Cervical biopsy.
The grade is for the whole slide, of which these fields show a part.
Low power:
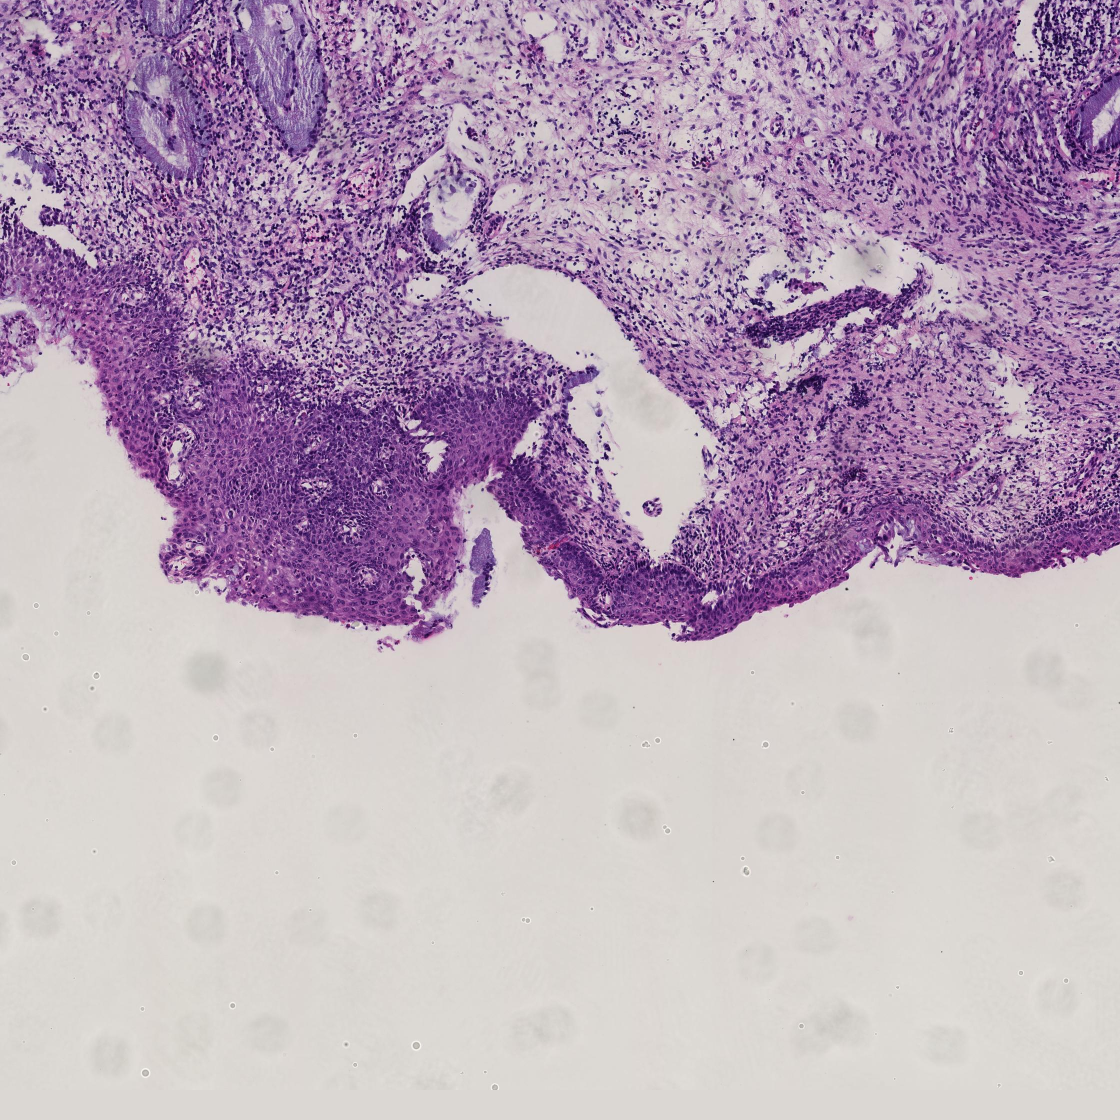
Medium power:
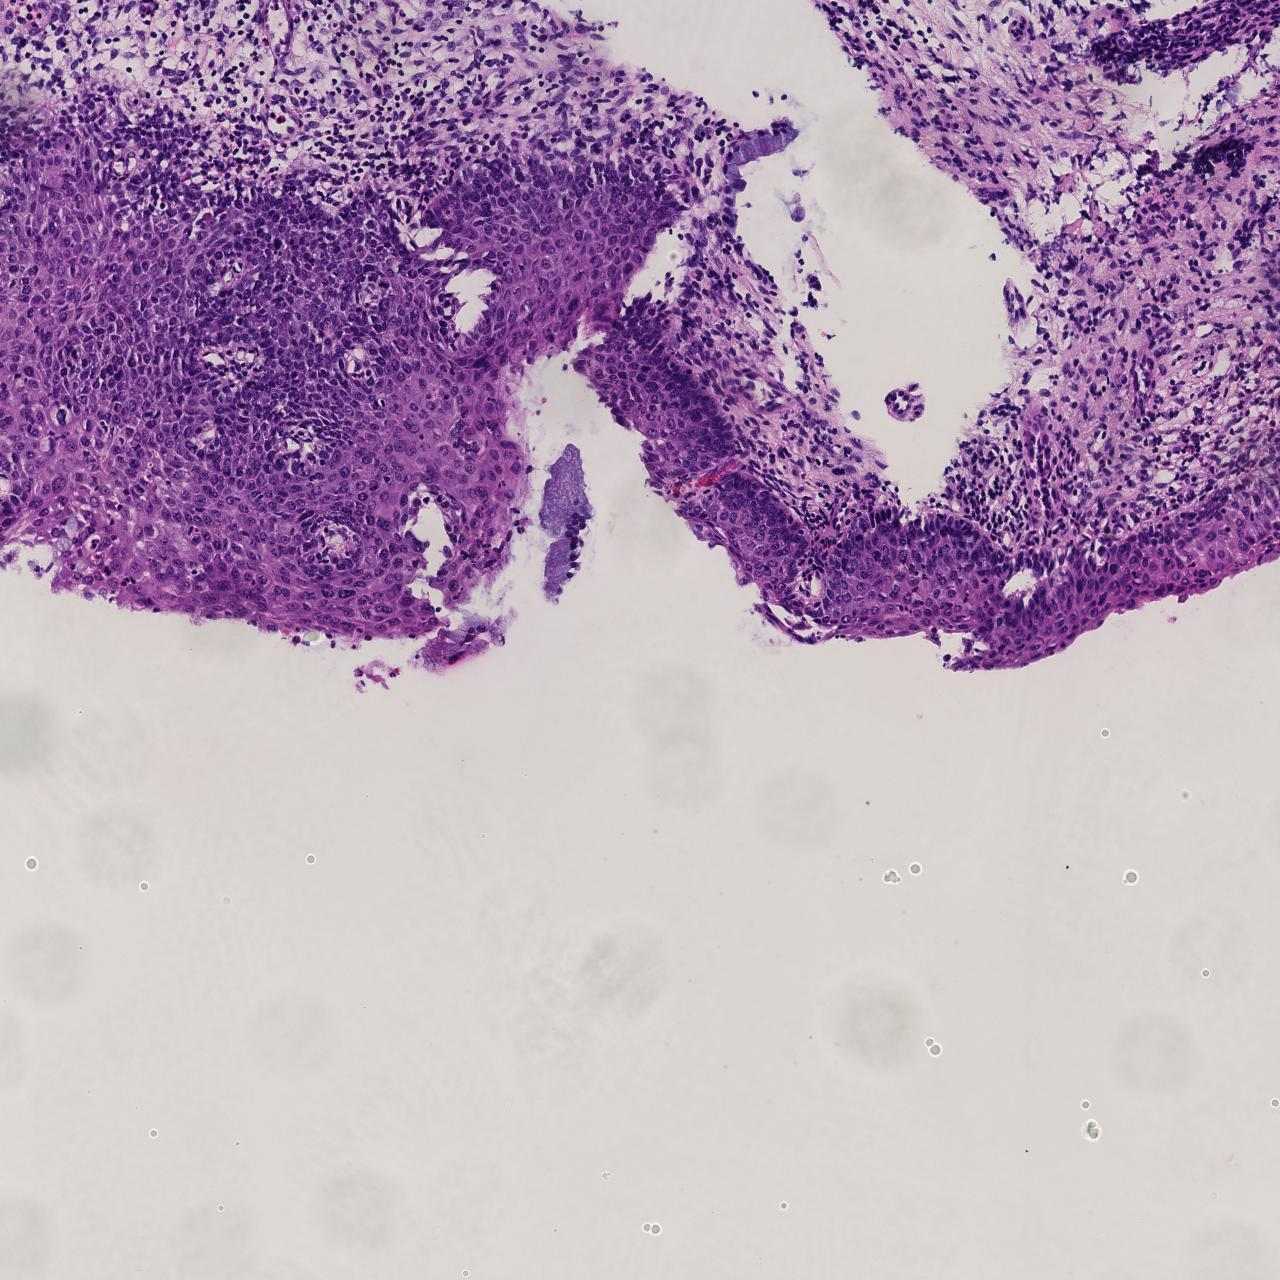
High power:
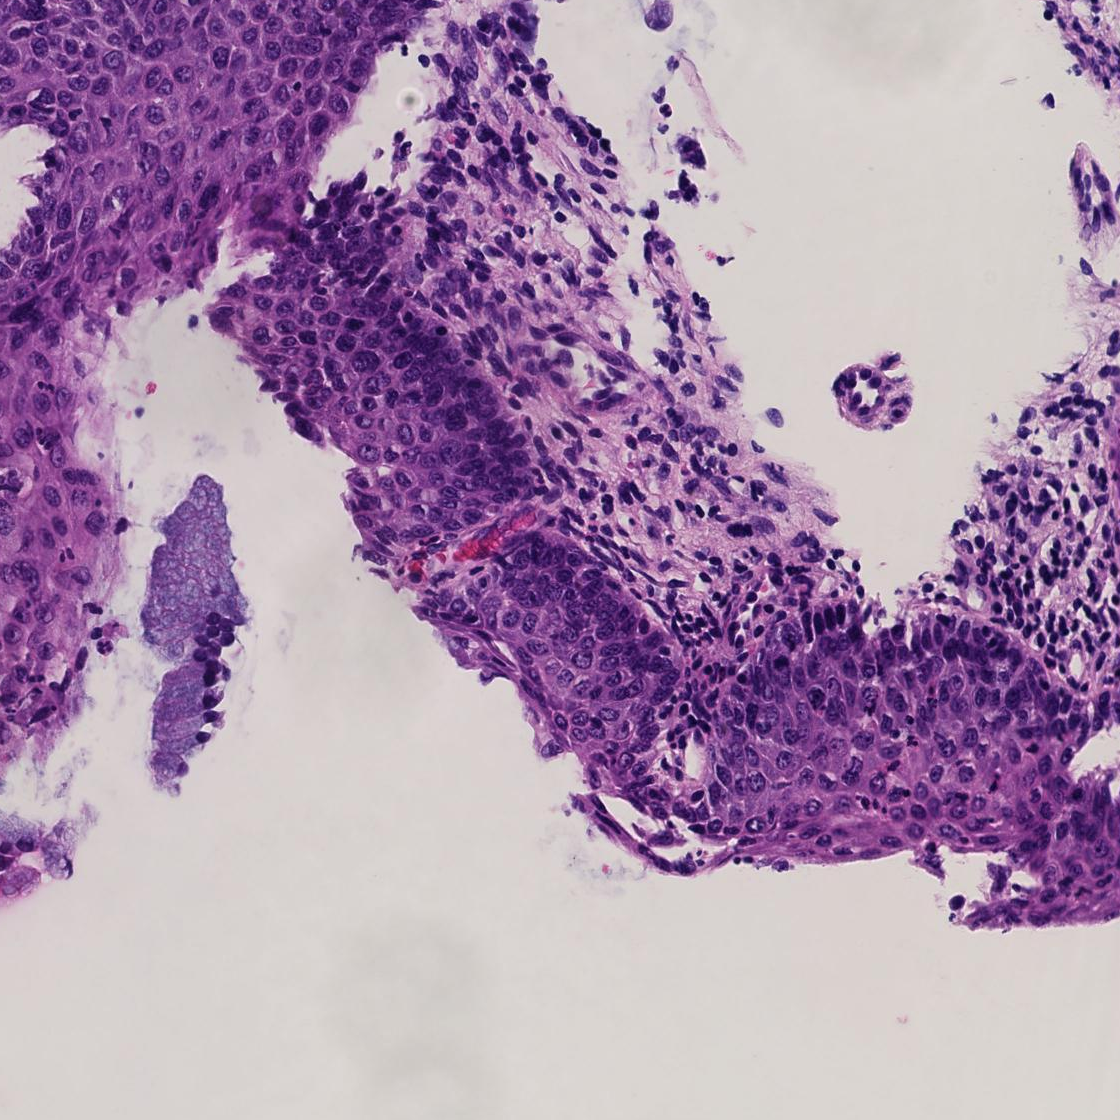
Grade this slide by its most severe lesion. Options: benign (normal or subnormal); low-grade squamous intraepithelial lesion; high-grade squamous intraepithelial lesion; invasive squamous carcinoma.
High-grade squamous intraepithelial lesion.